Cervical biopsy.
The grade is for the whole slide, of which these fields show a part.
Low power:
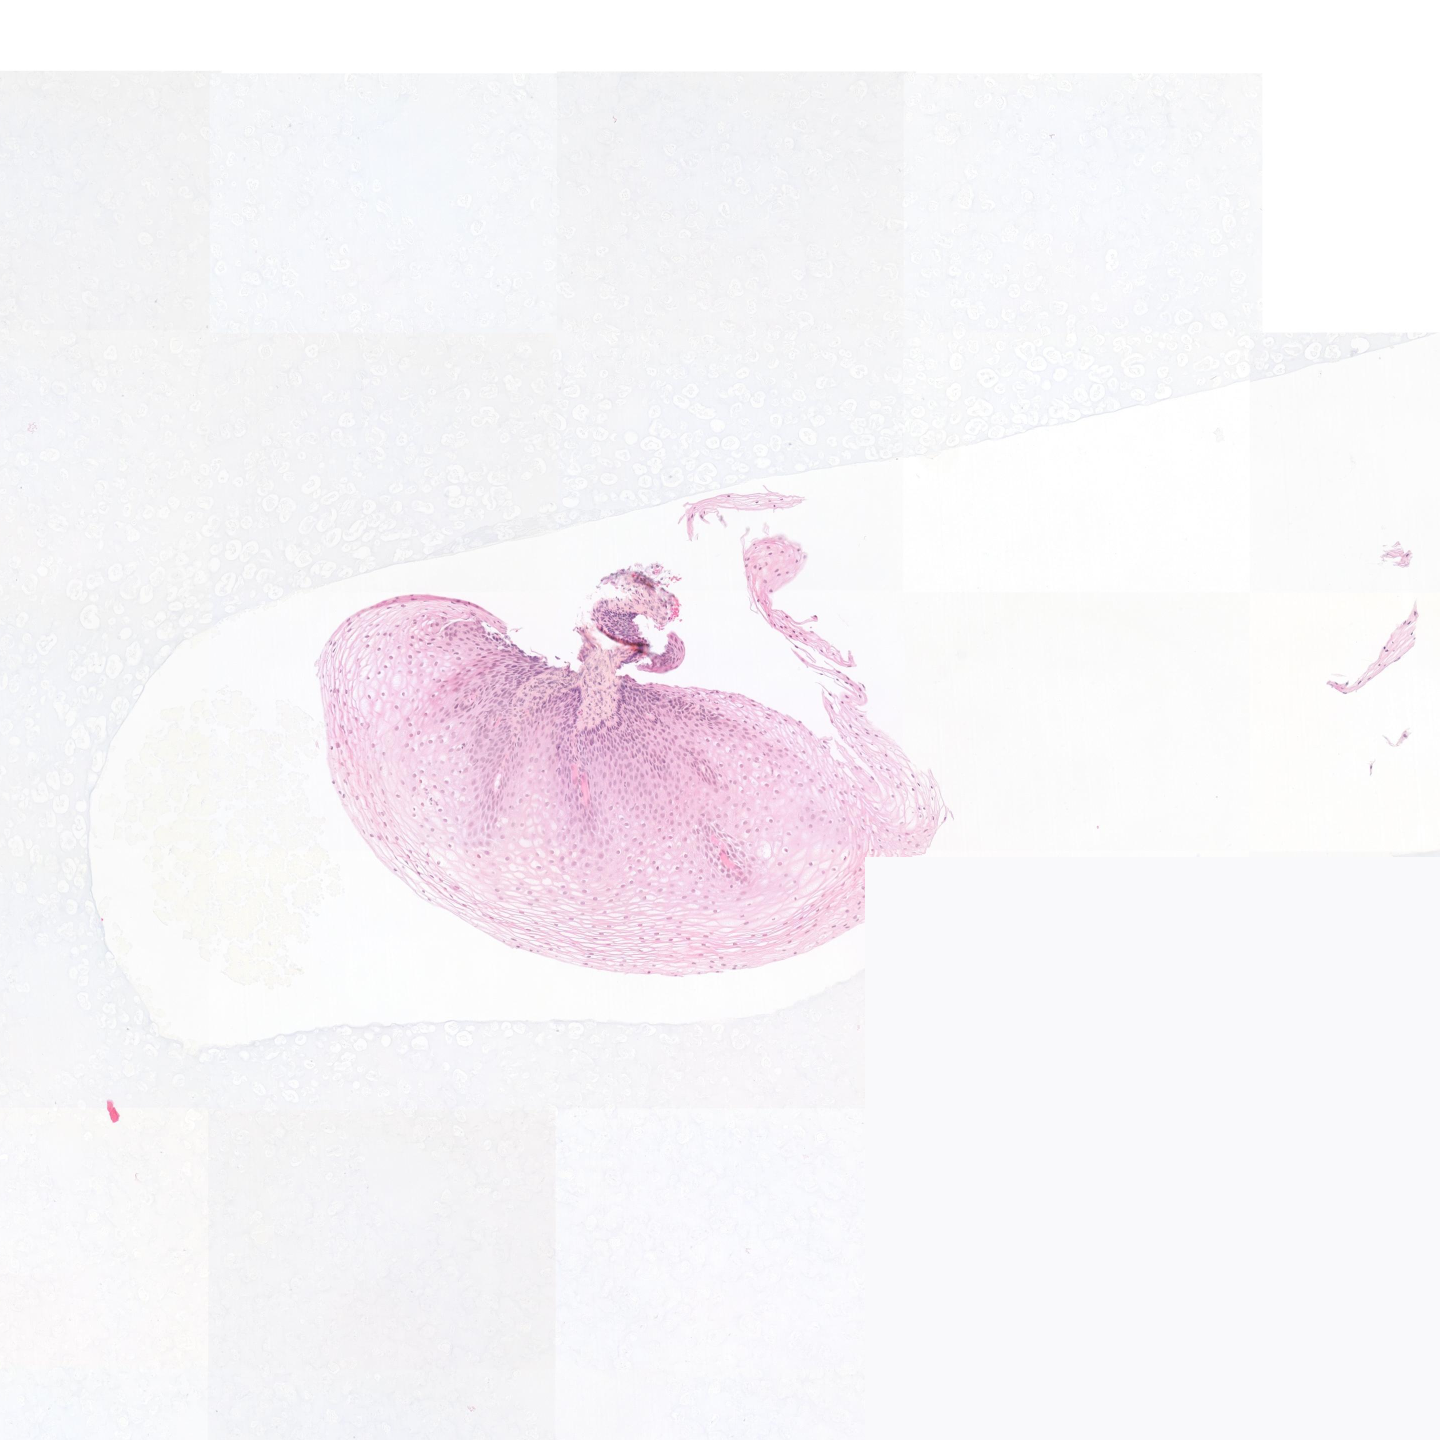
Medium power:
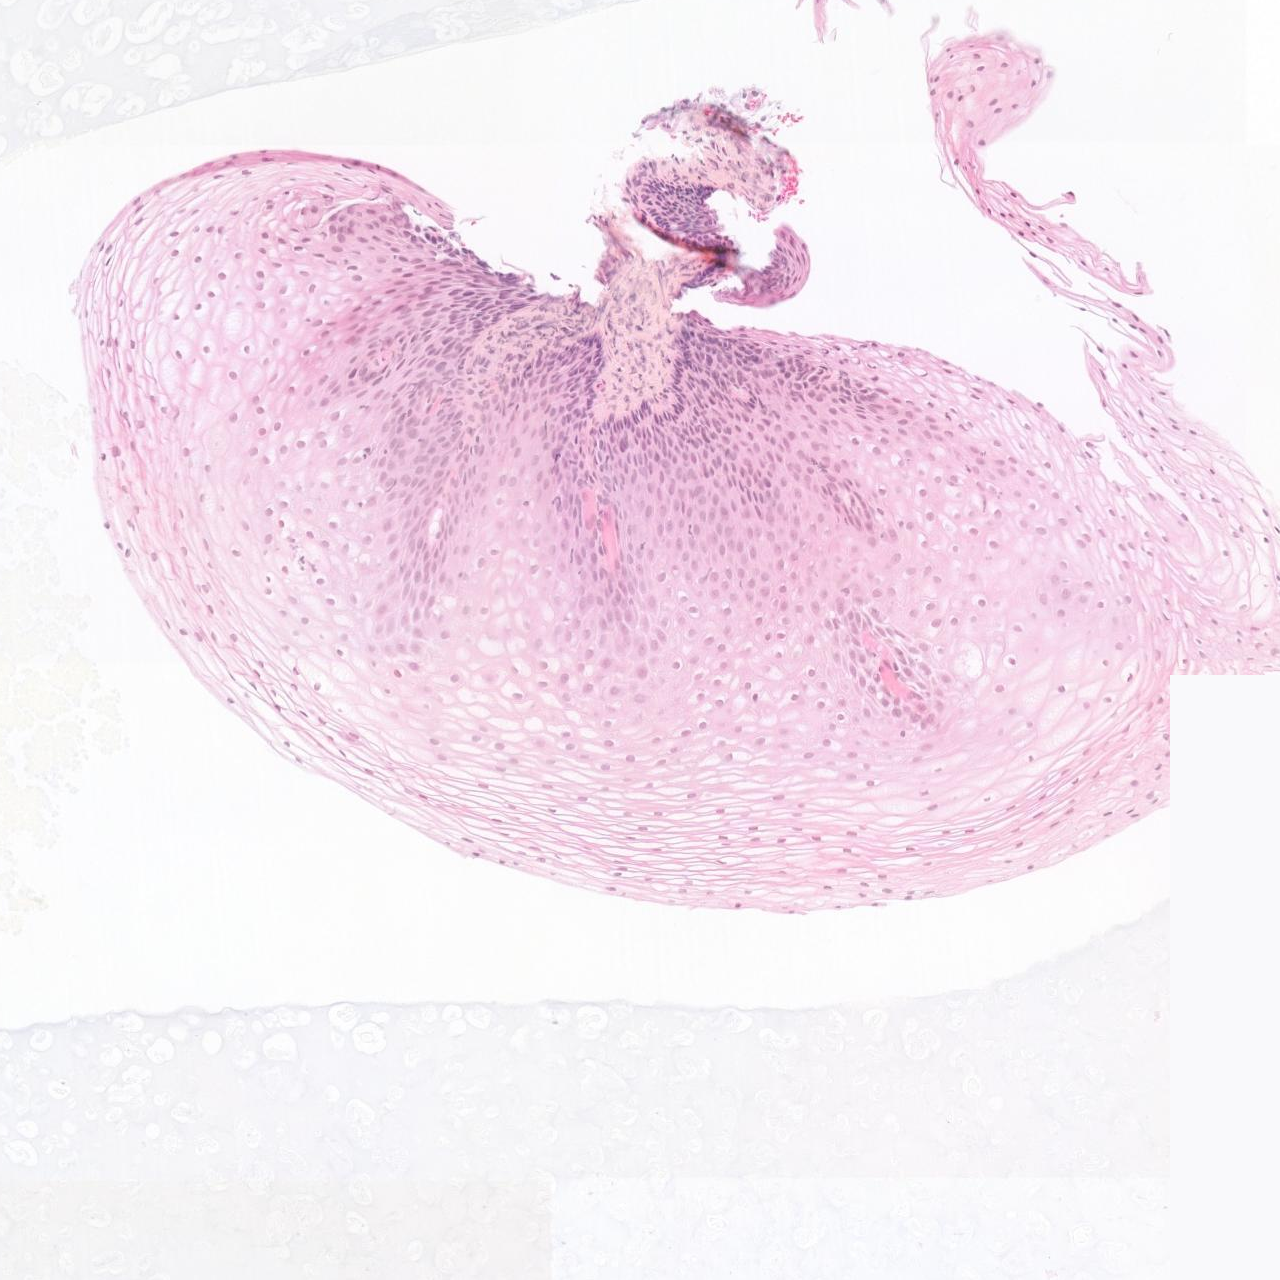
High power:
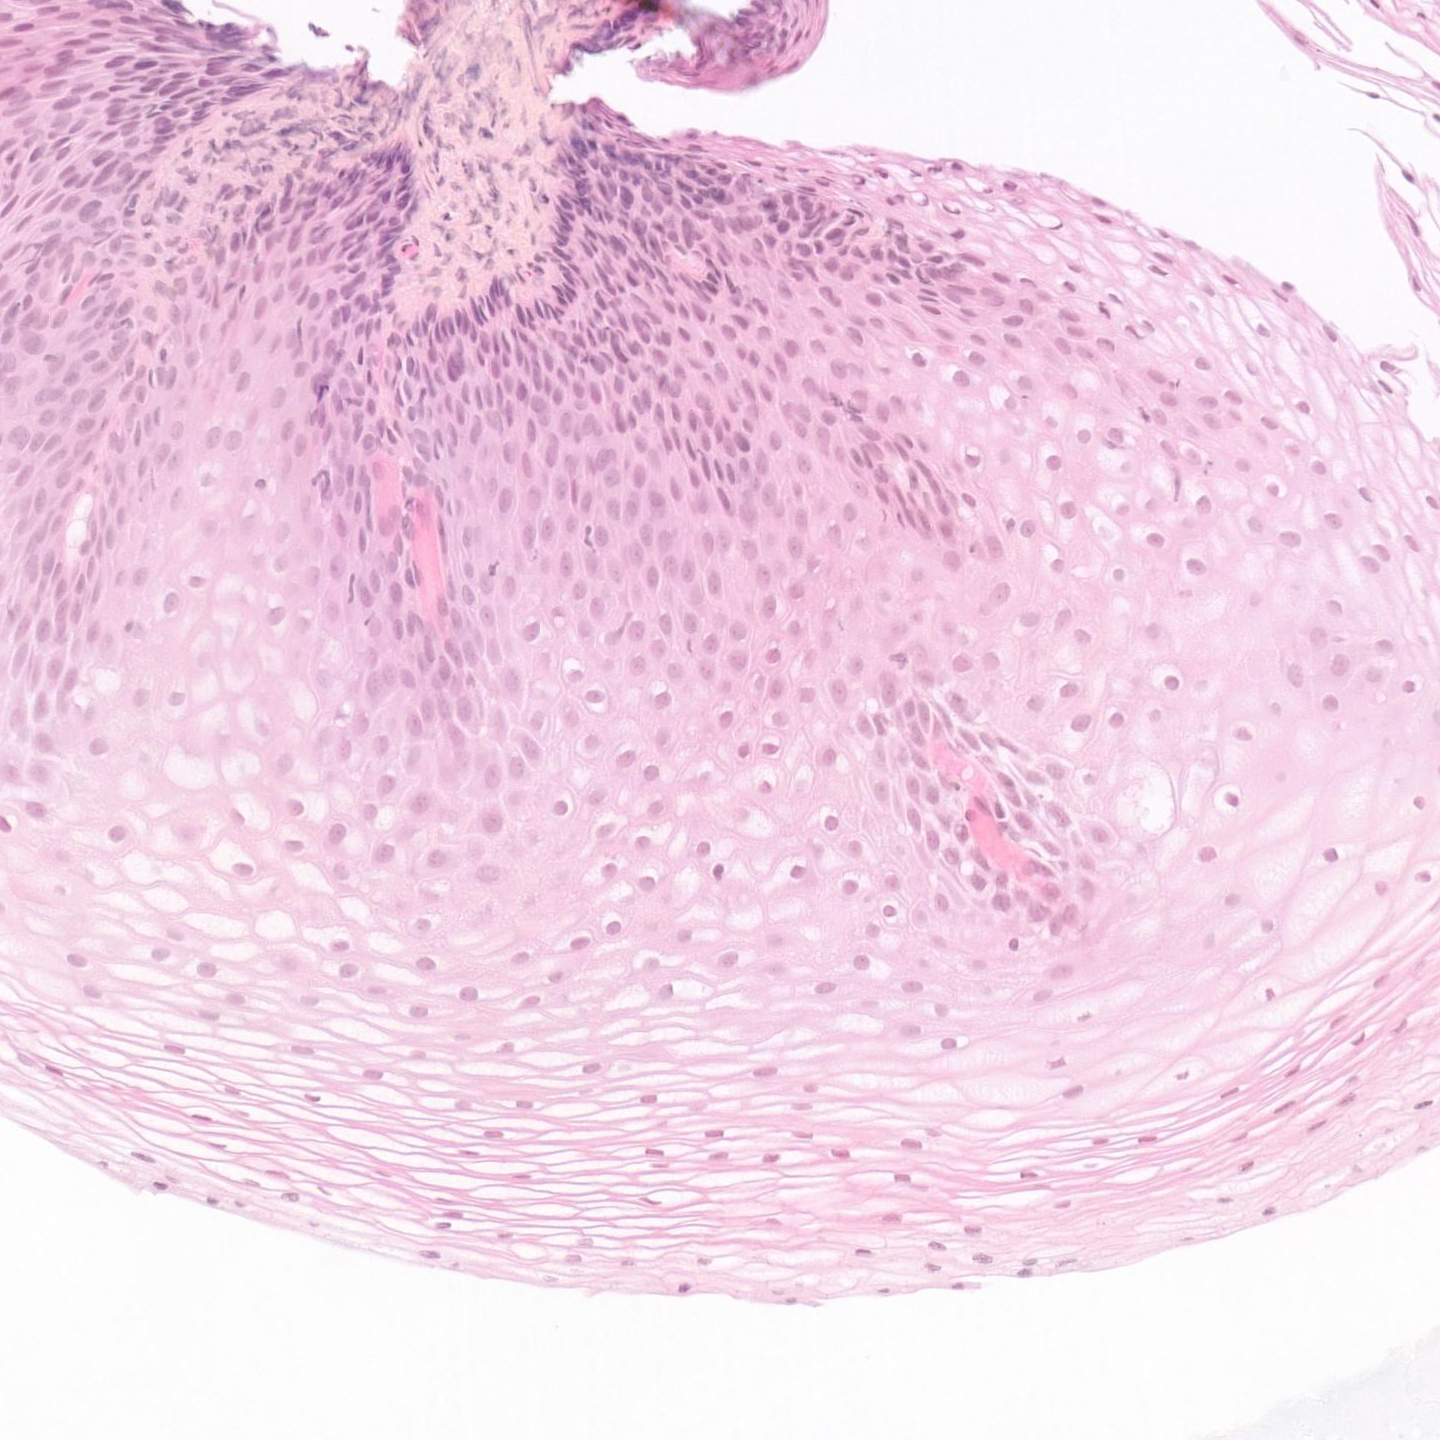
Benign.